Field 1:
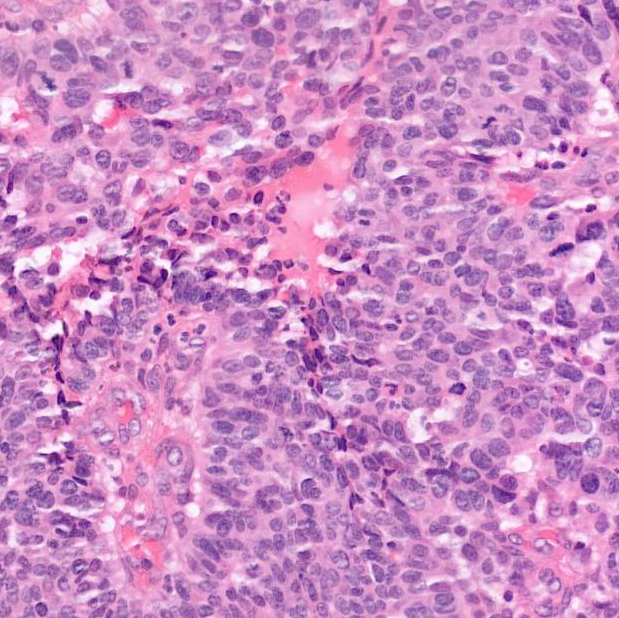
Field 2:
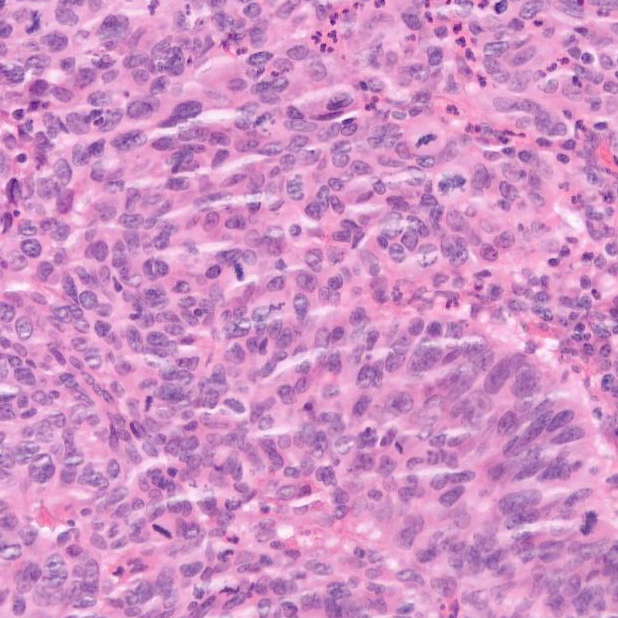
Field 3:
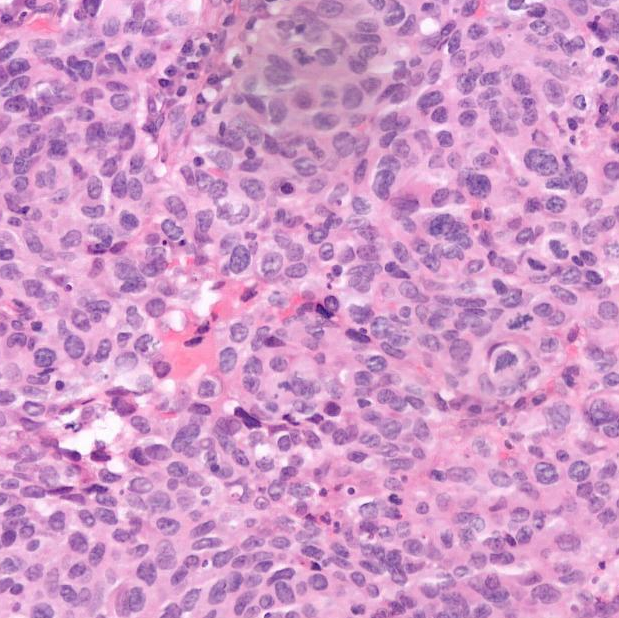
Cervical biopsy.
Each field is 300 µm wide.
Field 1: invasive cancer (squamous carcinoma).
Field 2: invasive cancer (squamous carcinoma).
Field 3: invasive cancer (squamous carcinoma).